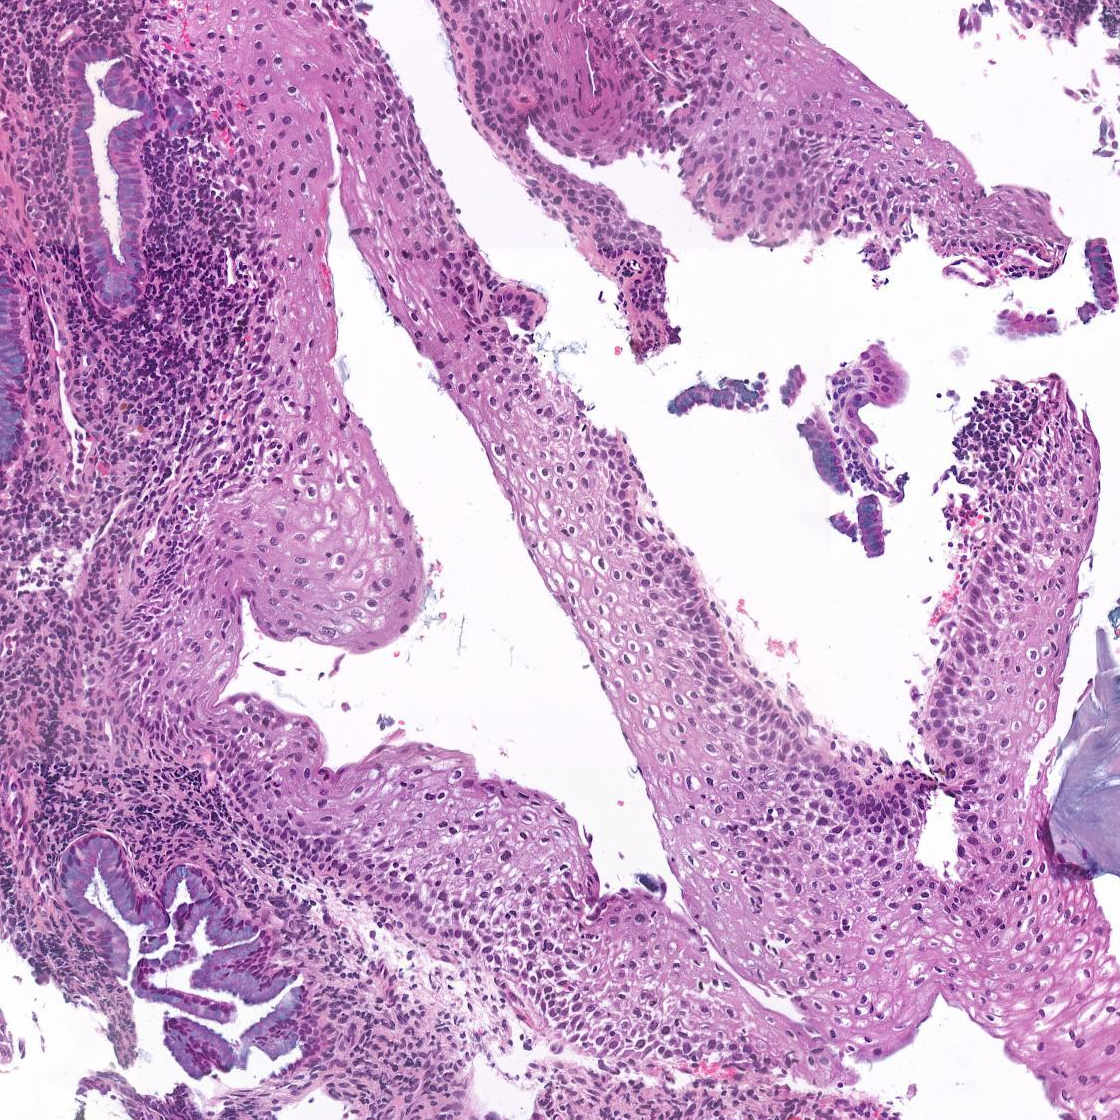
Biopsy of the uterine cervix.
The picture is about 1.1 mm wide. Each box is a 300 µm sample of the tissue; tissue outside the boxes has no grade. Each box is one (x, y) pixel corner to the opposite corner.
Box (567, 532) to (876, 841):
Benign (normal or subnormal).